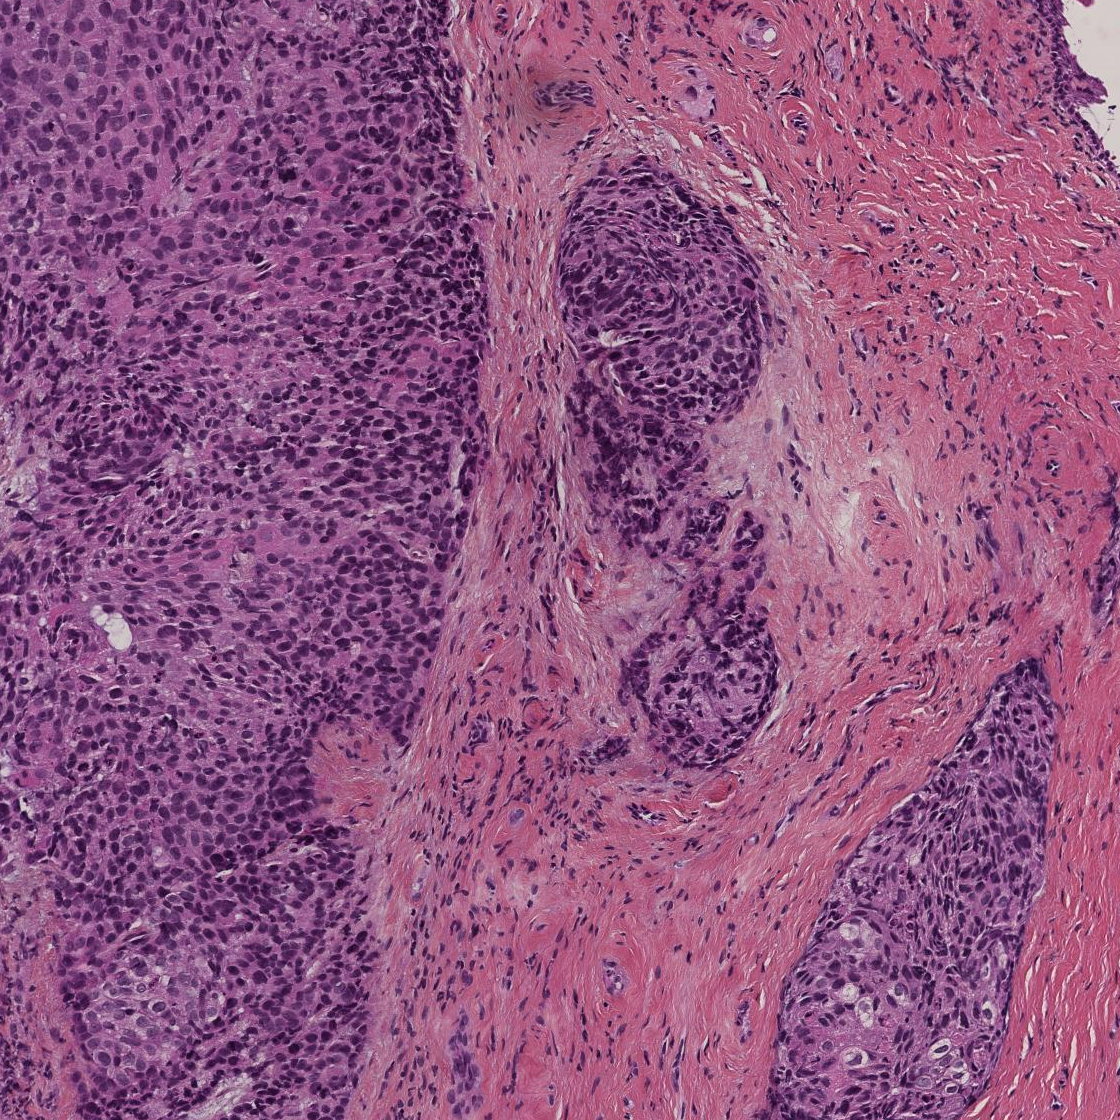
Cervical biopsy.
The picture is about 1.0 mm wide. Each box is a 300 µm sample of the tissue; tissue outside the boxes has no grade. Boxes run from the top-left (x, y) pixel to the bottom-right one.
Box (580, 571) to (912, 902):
Invasive squamous carcinoma.